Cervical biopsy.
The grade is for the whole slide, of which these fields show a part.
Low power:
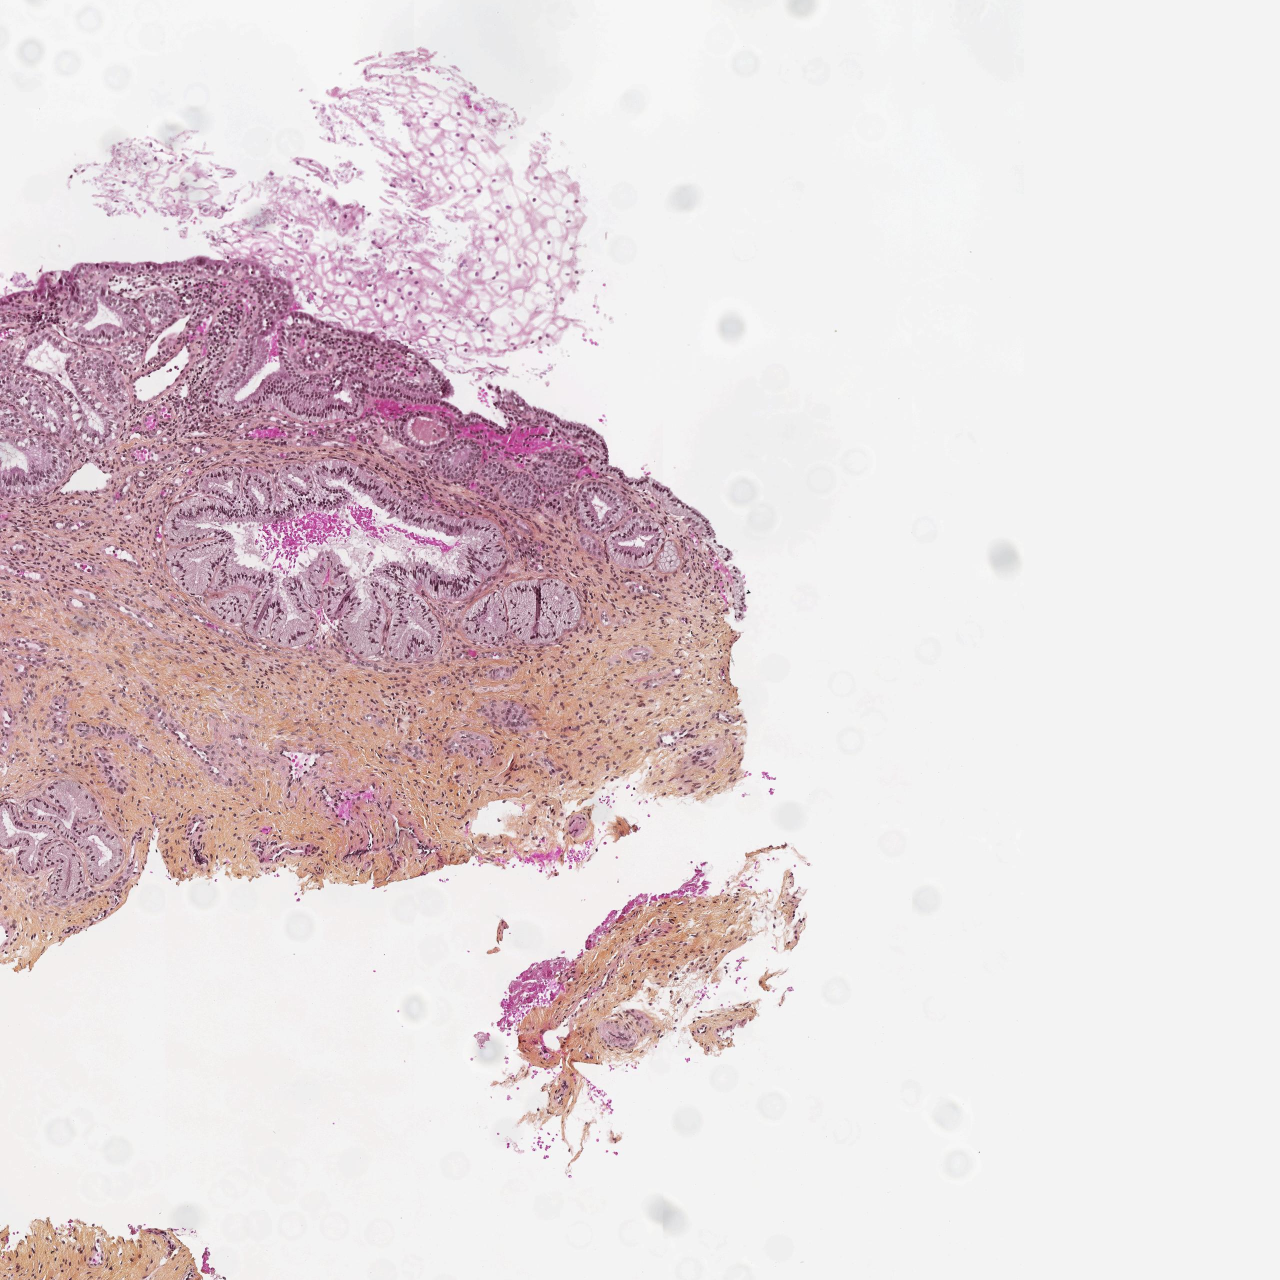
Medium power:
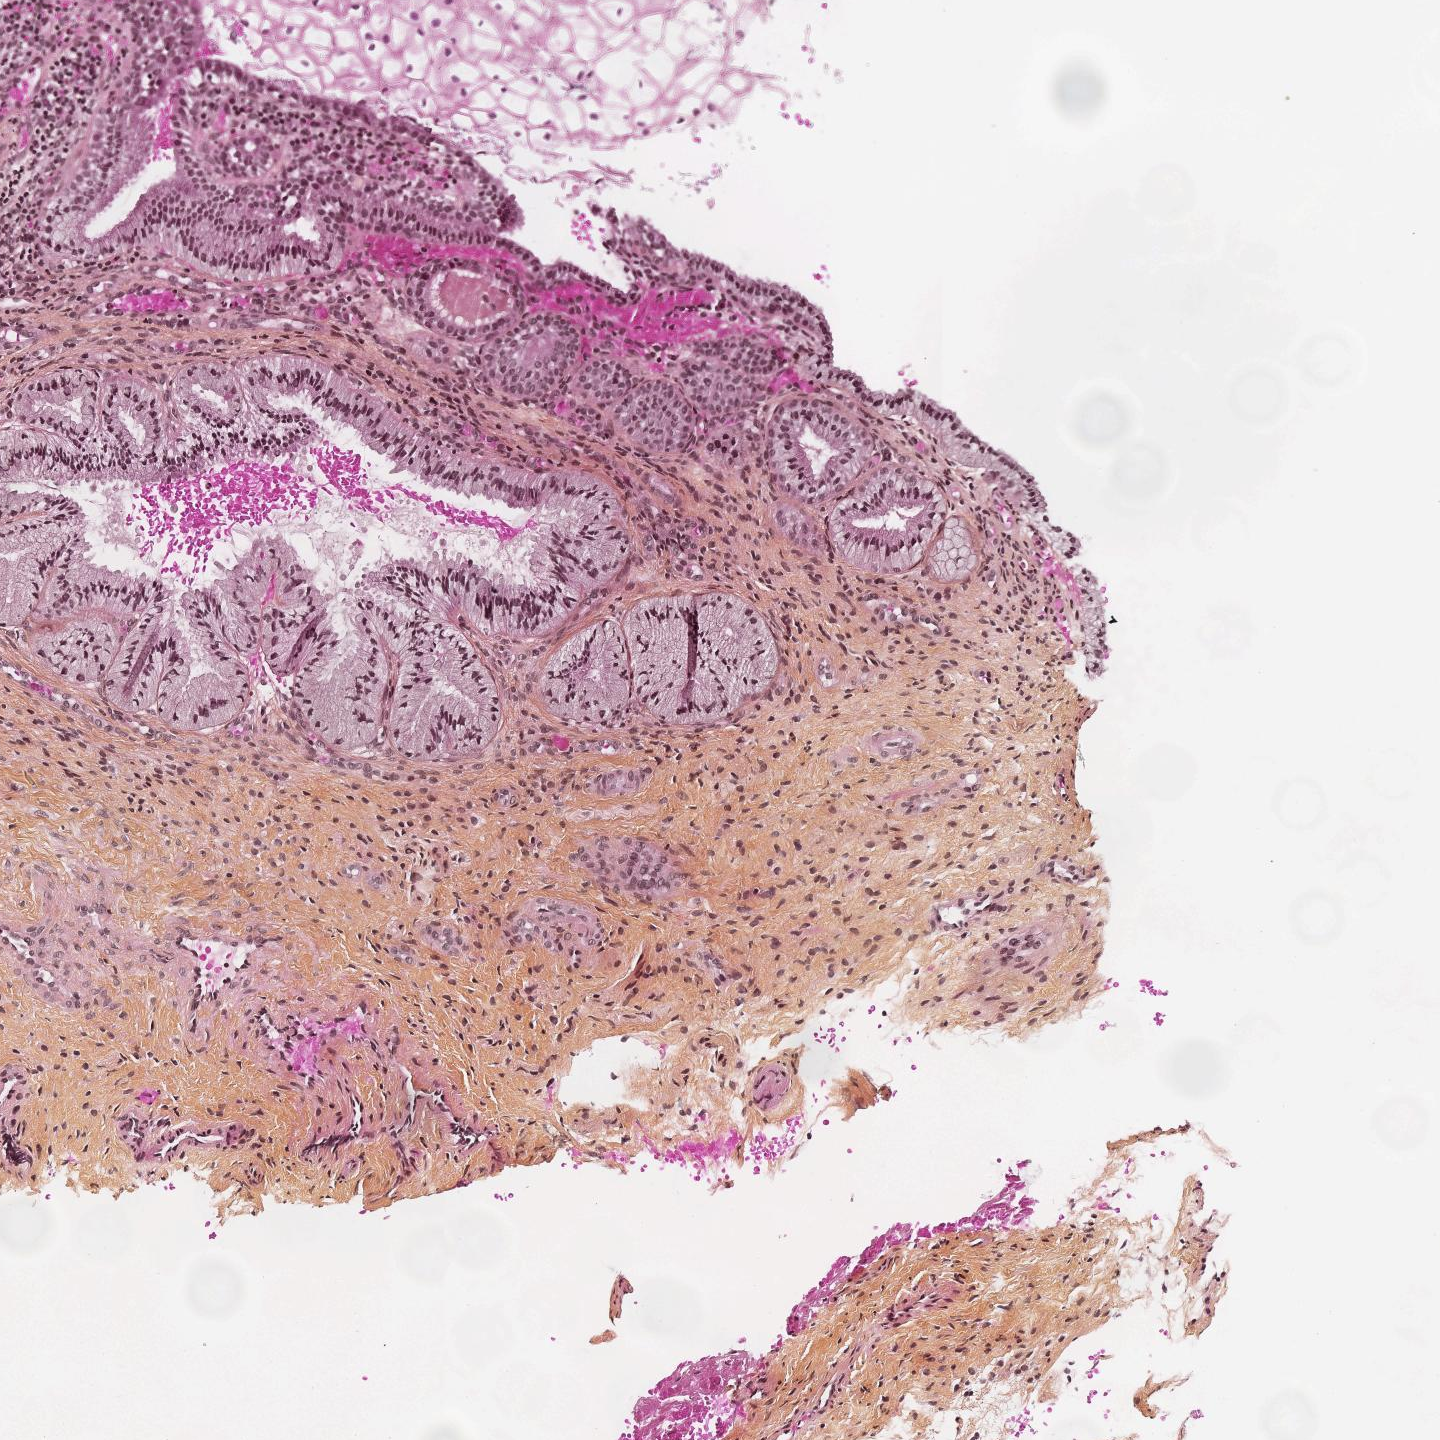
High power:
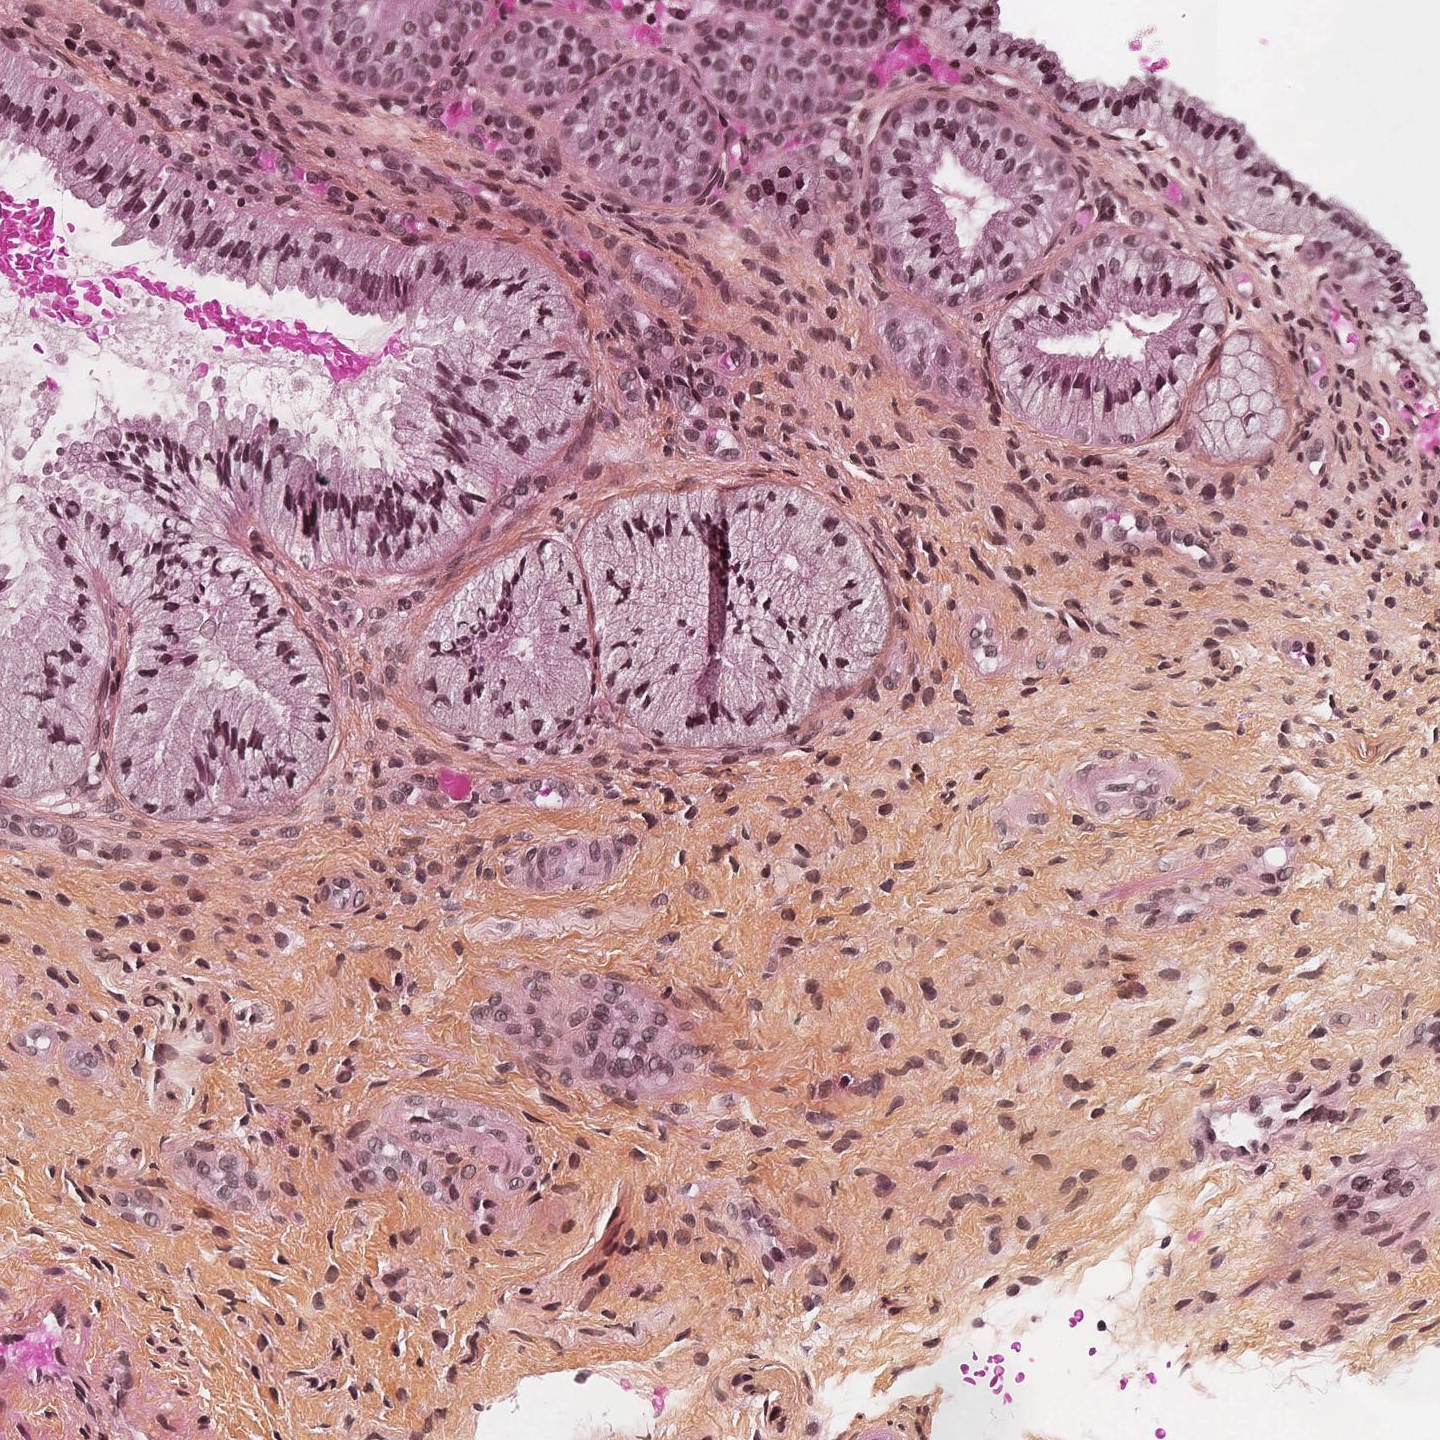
Most severe finding on the slide: benign.